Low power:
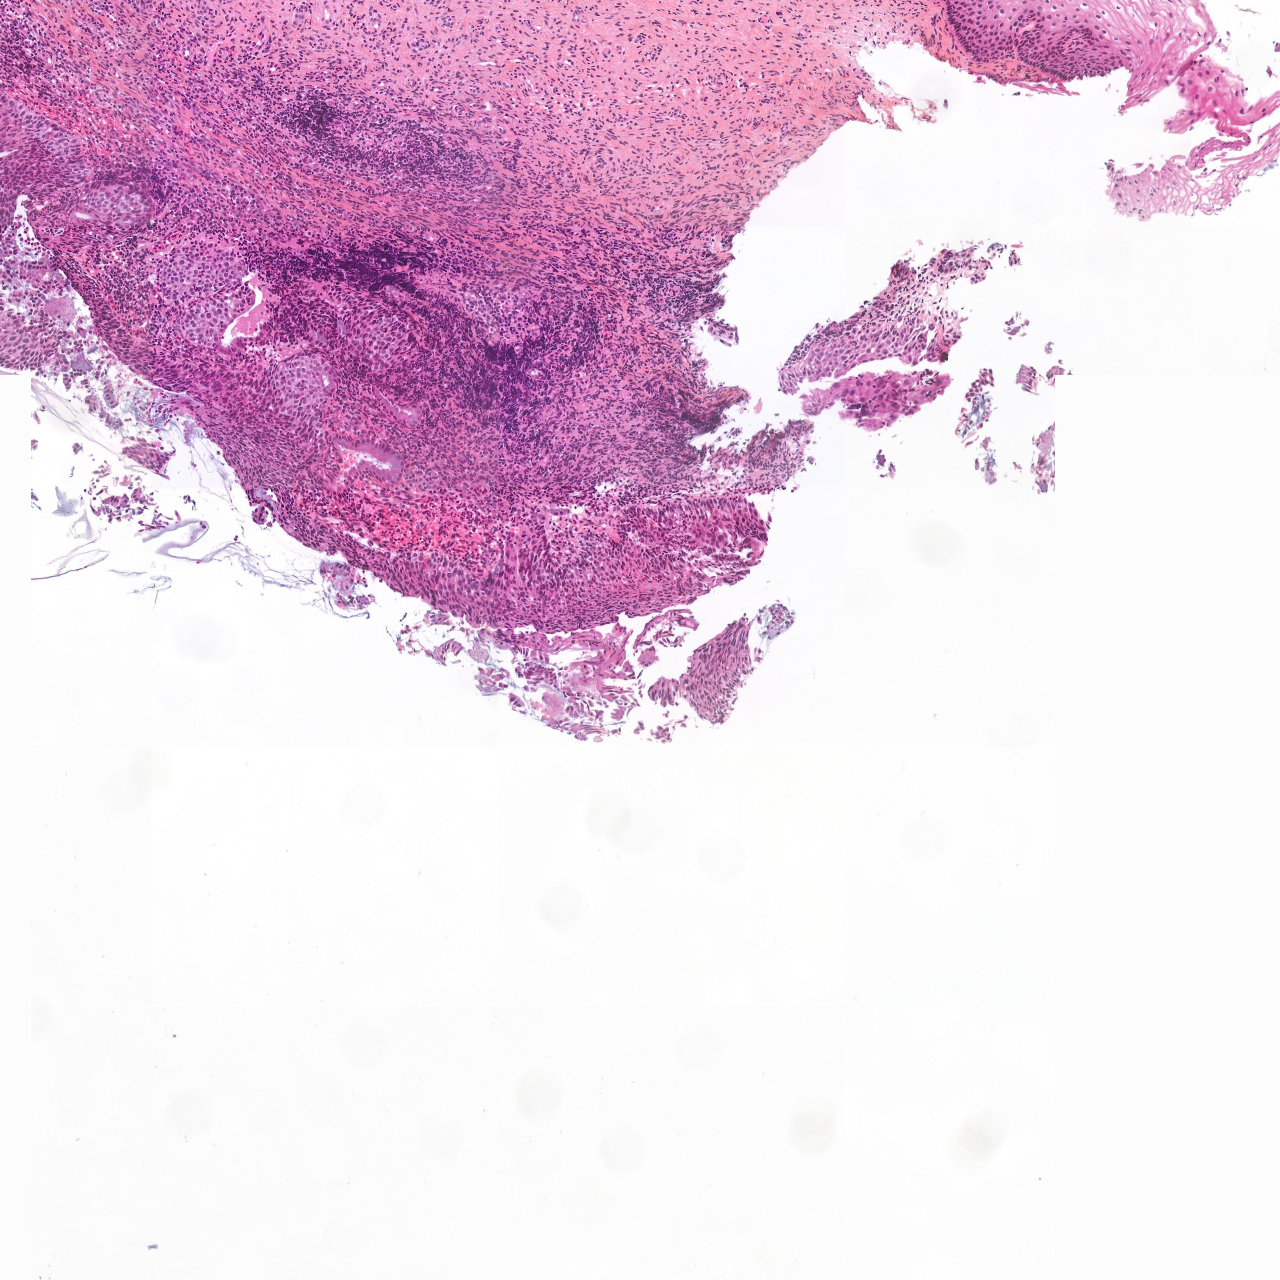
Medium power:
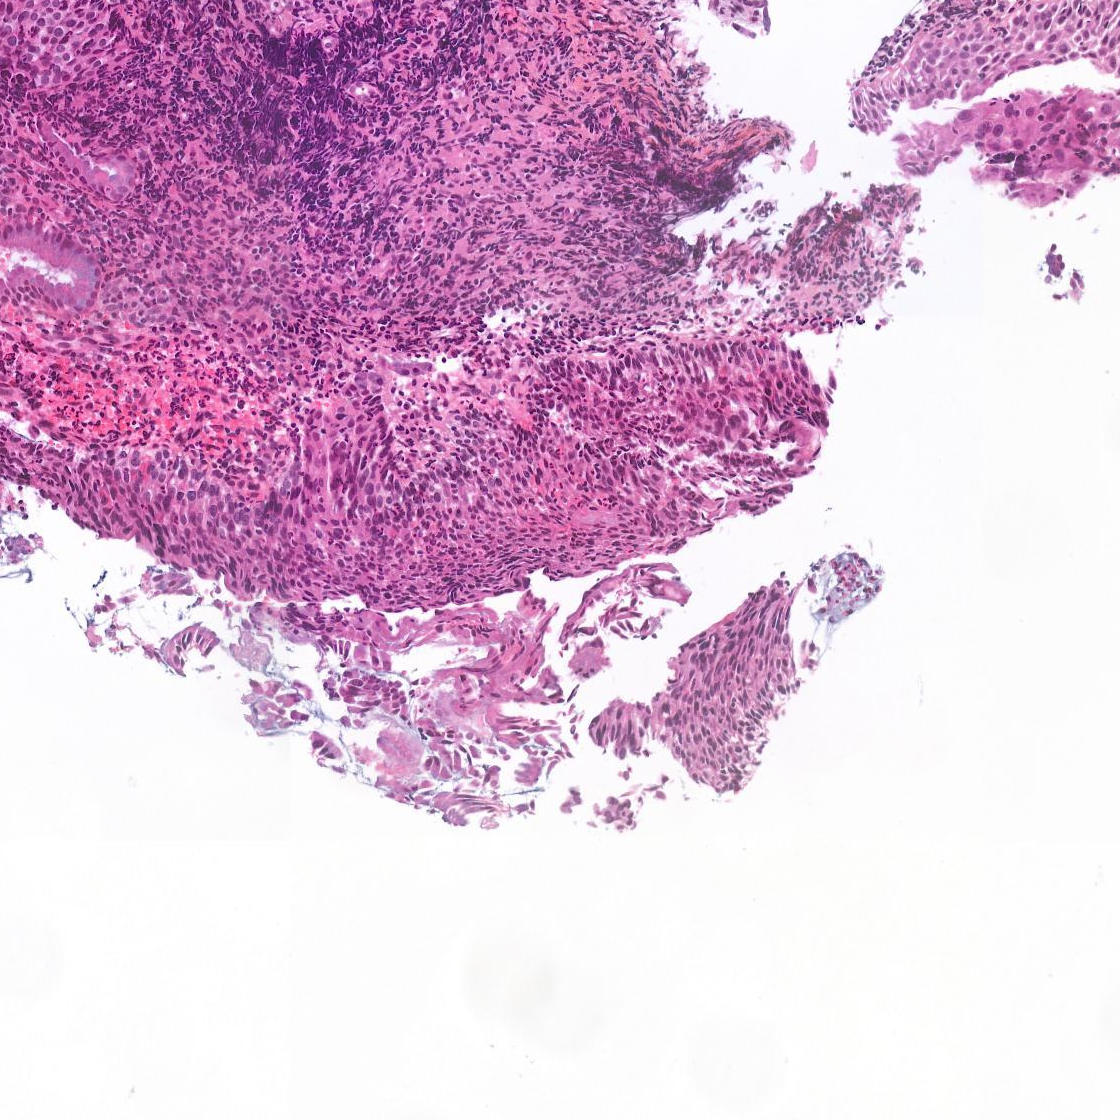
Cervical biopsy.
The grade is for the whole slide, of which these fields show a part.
Most severe finding on the slide: HSIL (high-grade squamous intraepithelial lesion).